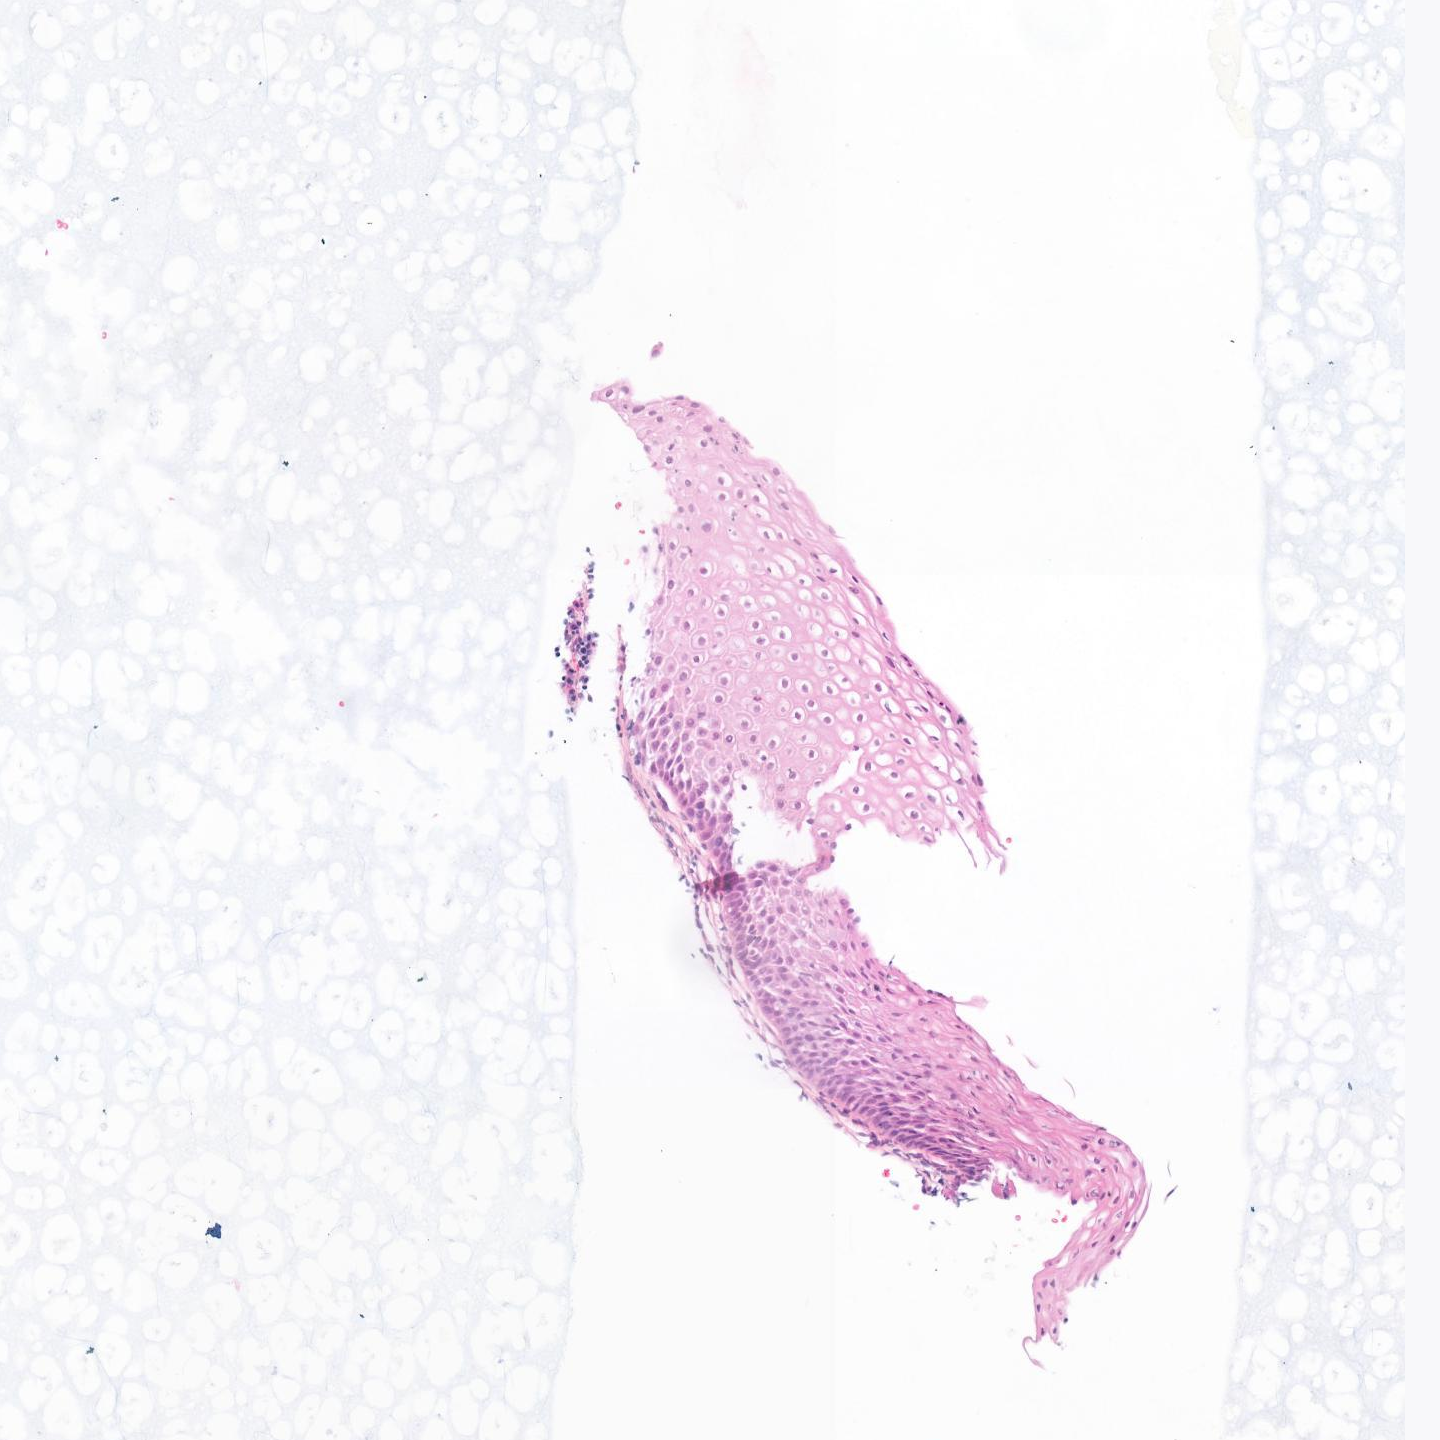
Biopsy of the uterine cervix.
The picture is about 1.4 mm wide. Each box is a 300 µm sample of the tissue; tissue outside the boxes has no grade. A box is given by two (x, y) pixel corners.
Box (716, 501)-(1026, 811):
LSIL (low-grade squamous intraepithelial lesion).